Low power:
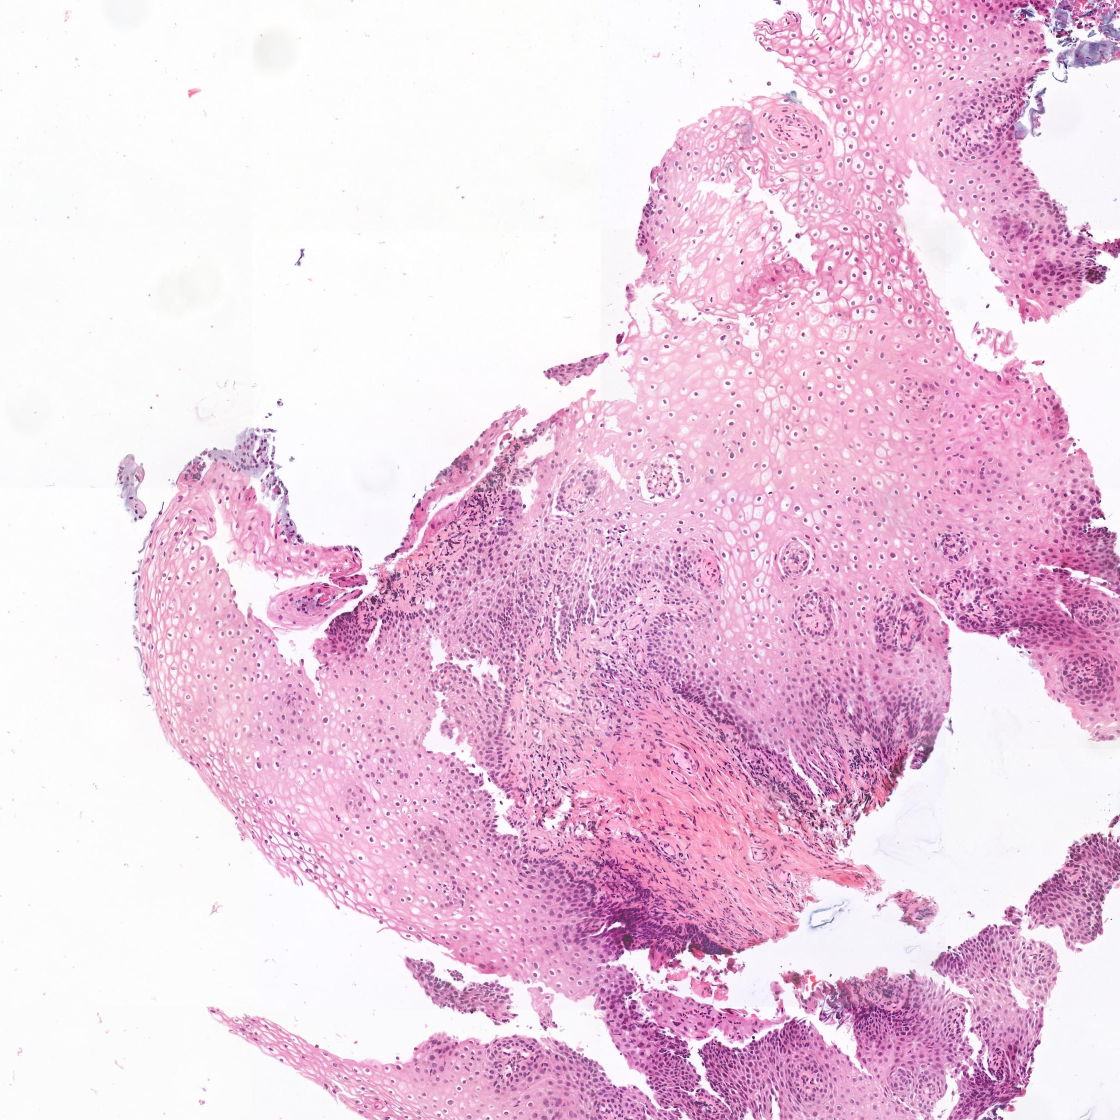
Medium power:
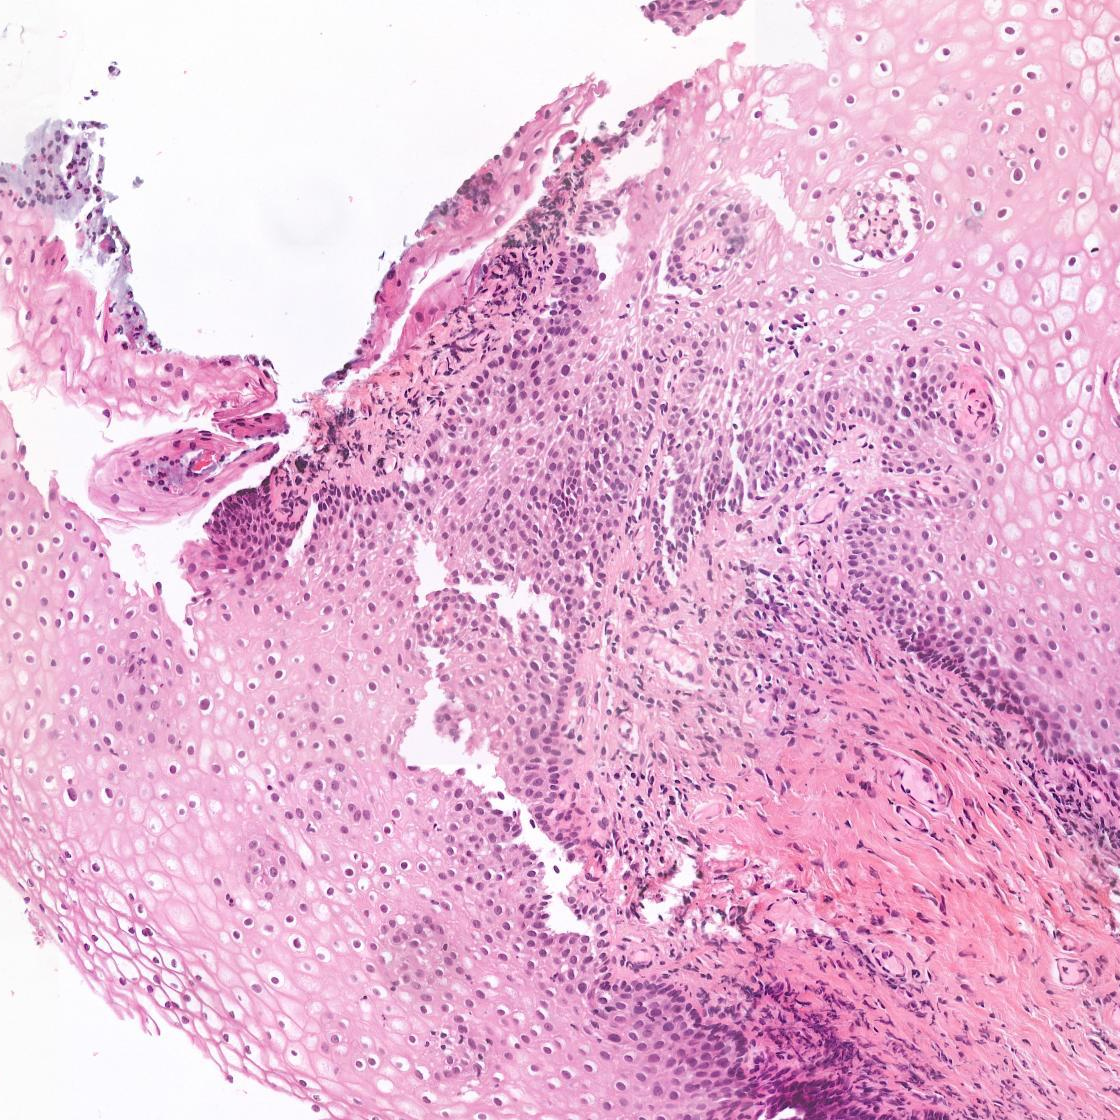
Cervical biopsy.
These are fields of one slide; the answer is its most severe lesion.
Slide grade: benign.